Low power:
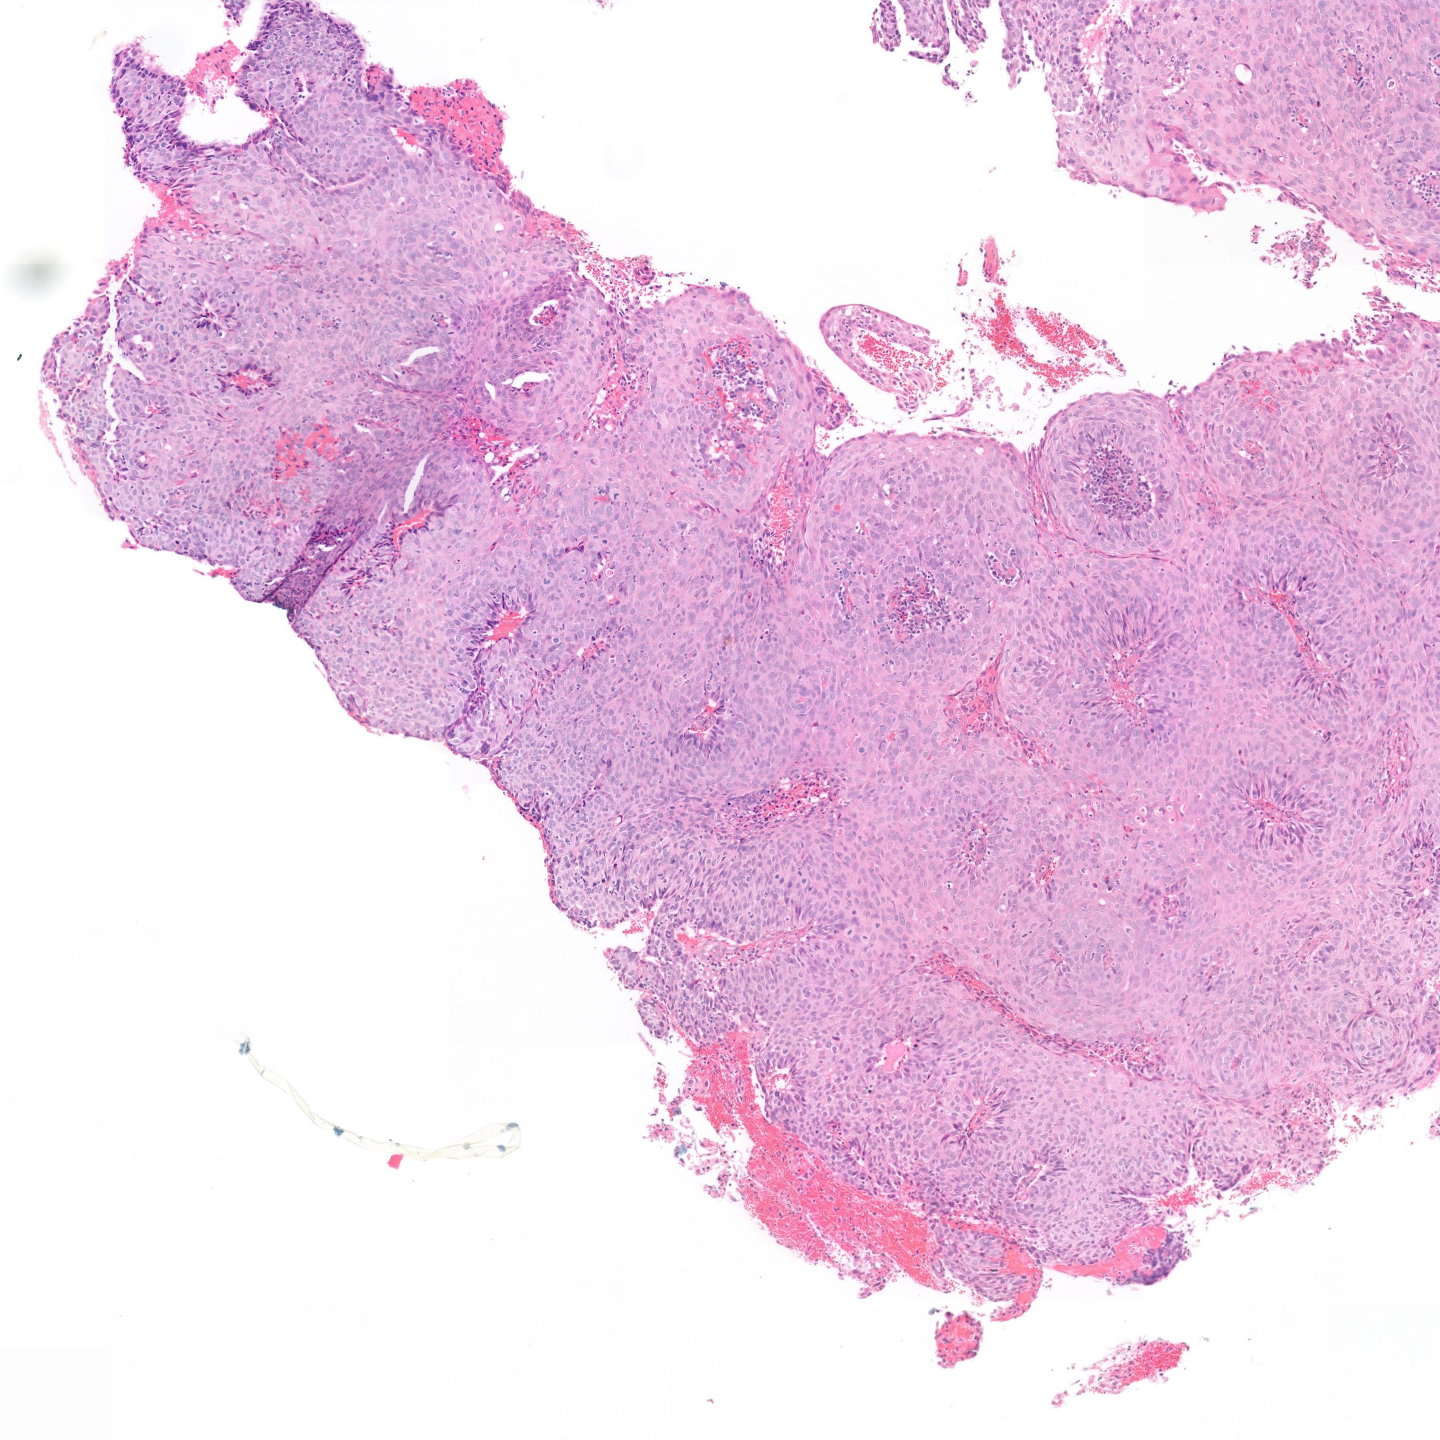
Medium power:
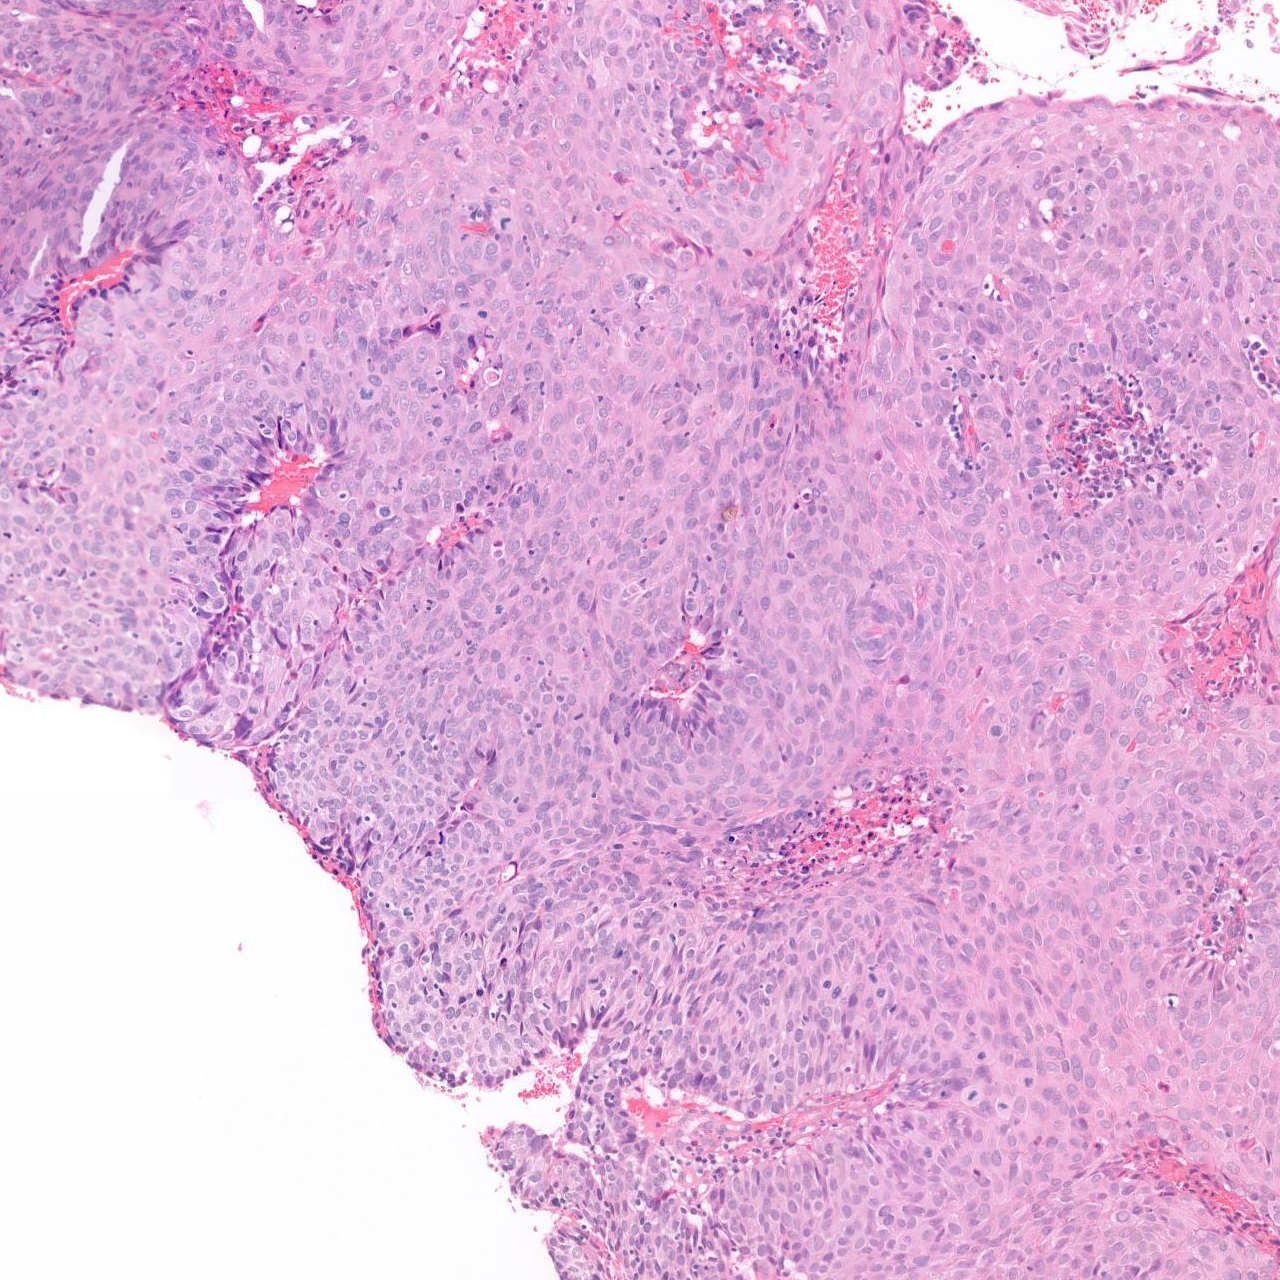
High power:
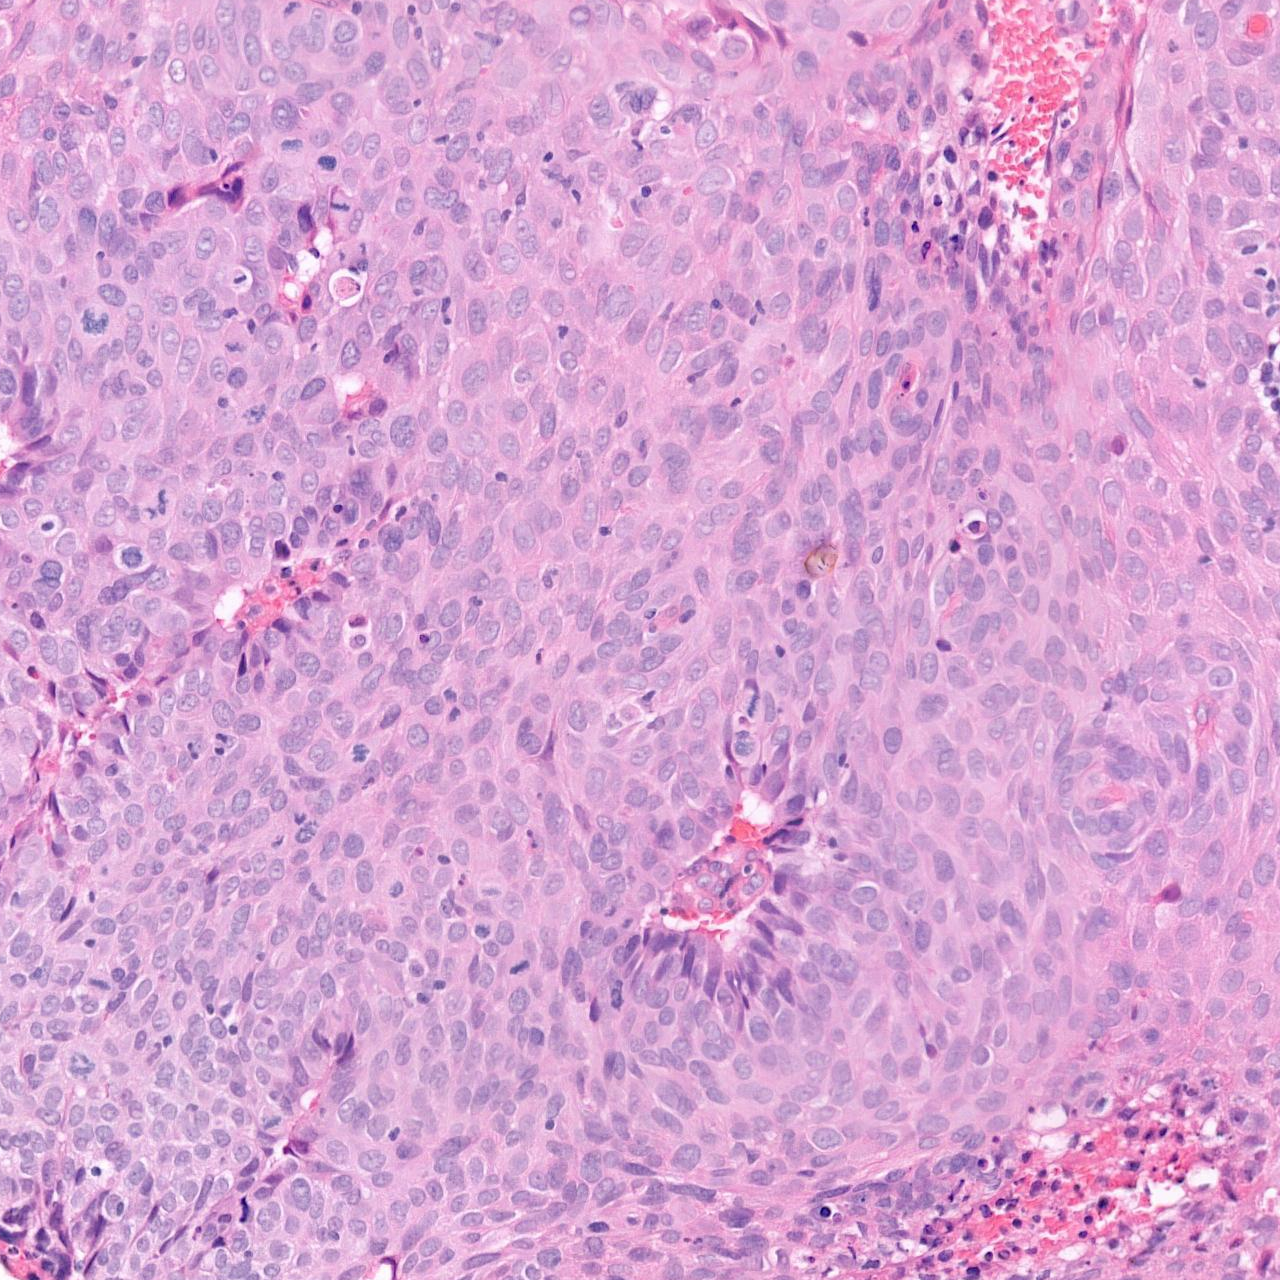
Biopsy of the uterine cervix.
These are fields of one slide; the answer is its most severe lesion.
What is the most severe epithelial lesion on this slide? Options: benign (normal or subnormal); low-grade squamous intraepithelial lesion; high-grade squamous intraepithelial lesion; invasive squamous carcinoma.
Invasive squamous carcinoma.